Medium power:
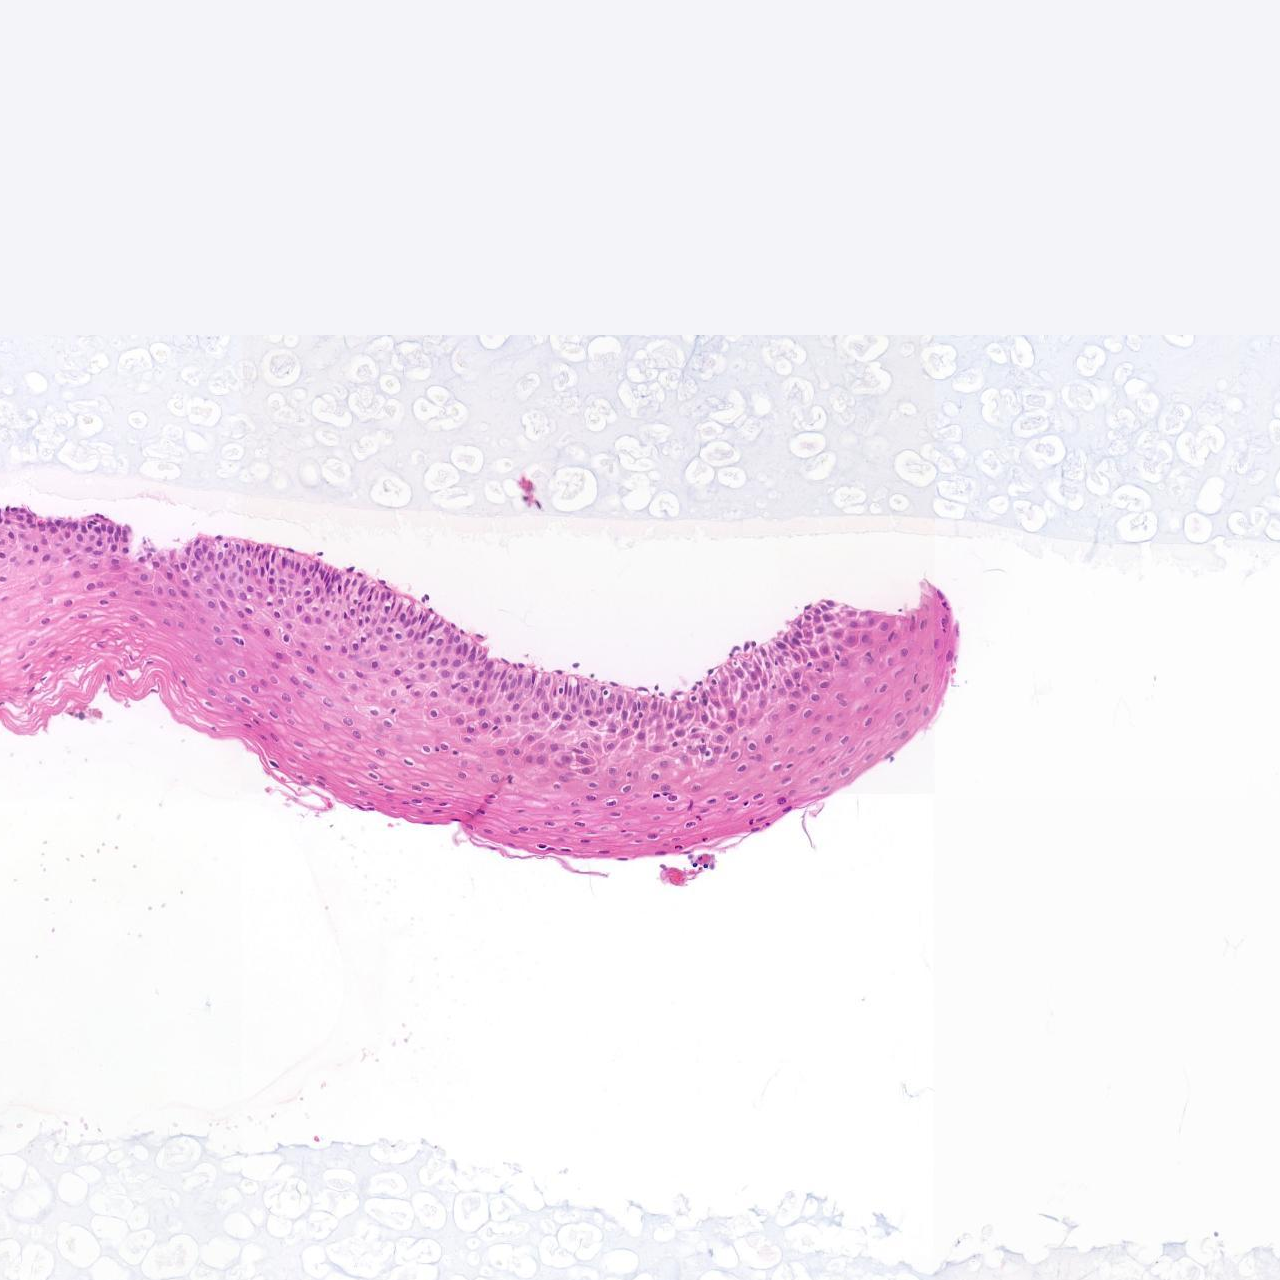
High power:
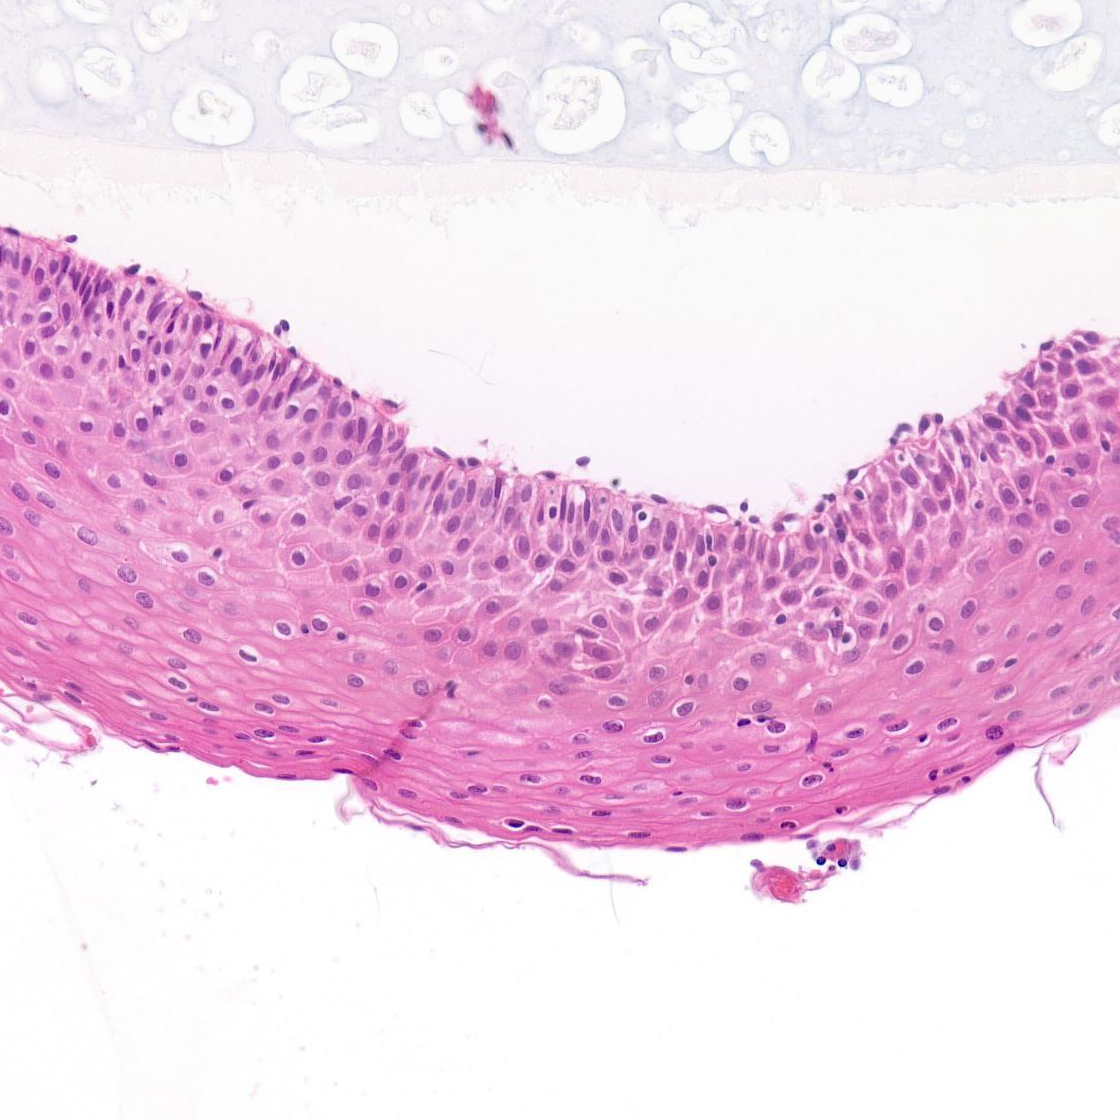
Biopsy of the uterine cervix.
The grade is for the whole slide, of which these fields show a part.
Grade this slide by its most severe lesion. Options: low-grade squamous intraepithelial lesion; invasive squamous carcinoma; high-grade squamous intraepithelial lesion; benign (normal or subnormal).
Benign (normal or subnormal).